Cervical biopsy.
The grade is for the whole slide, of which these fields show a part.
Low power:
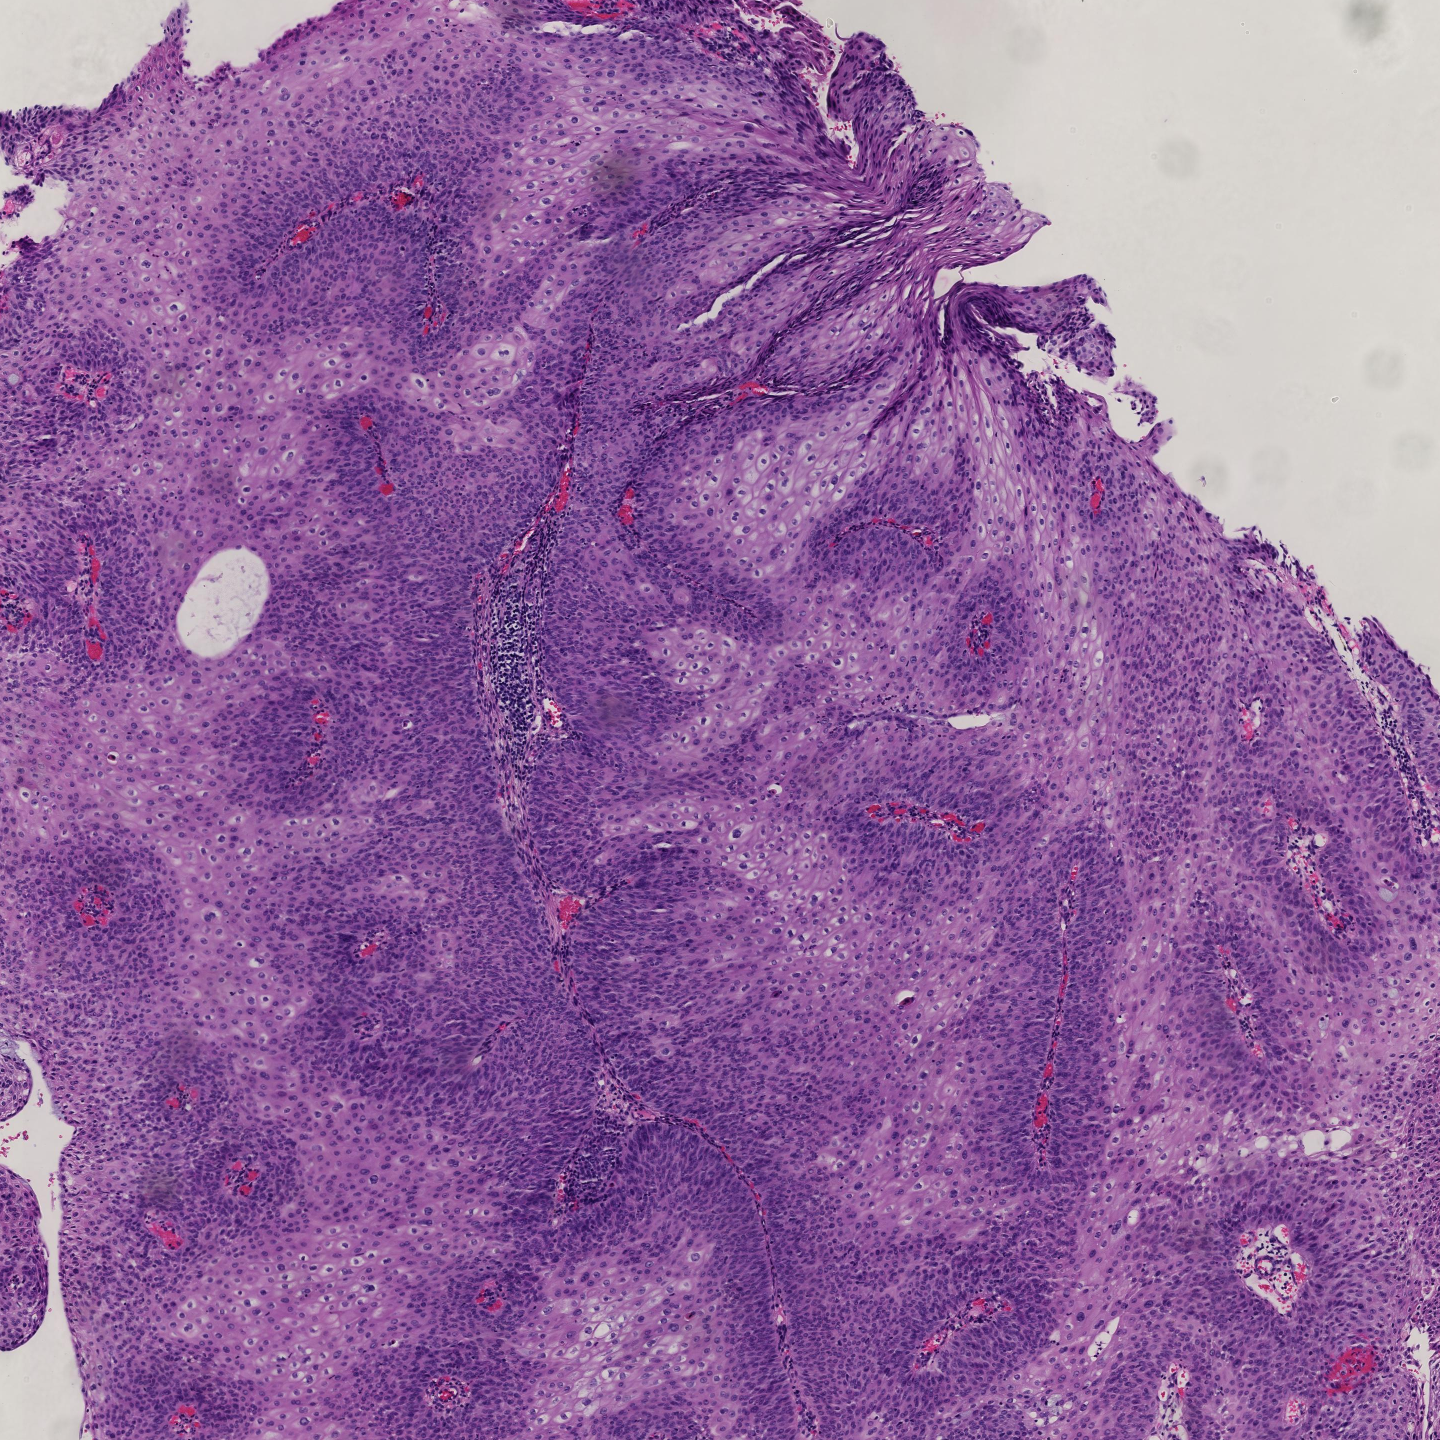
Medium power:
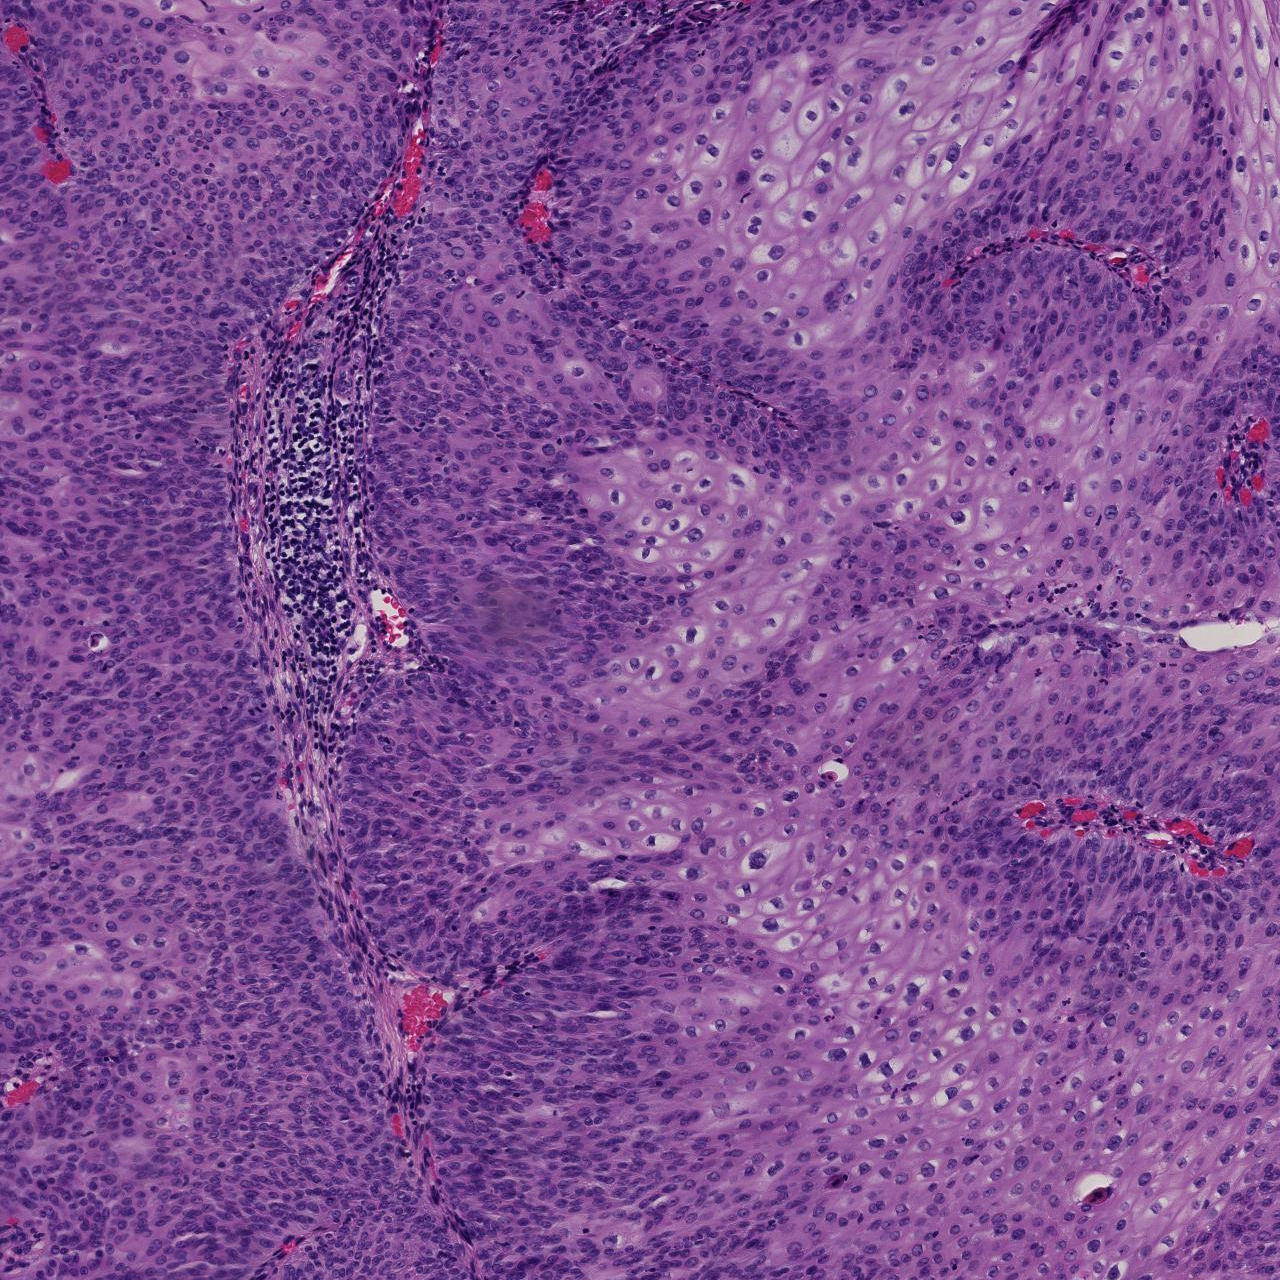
Most severe finding on the slide: LSIL (low-grade squamous intraepithelial lesion).